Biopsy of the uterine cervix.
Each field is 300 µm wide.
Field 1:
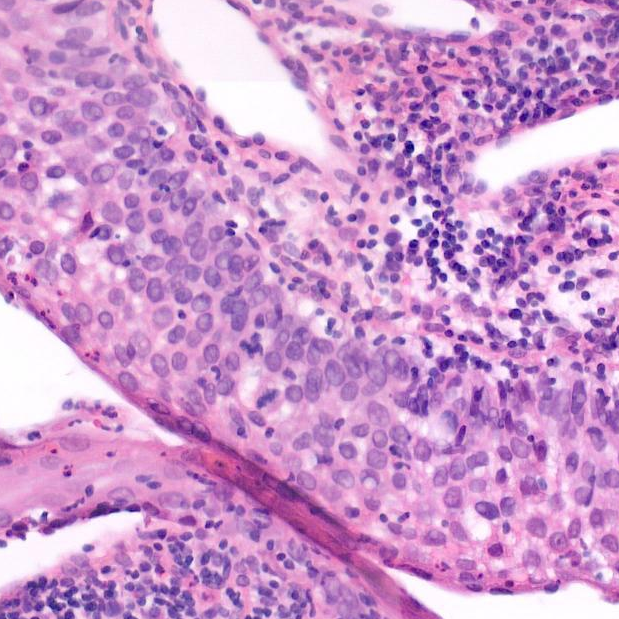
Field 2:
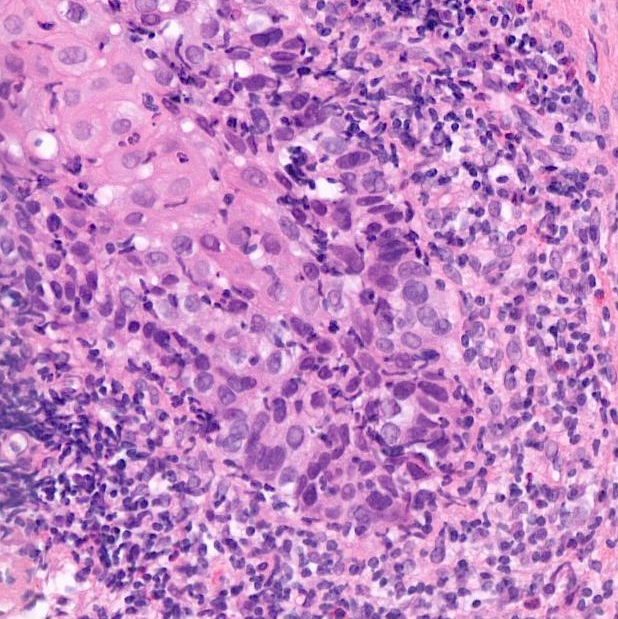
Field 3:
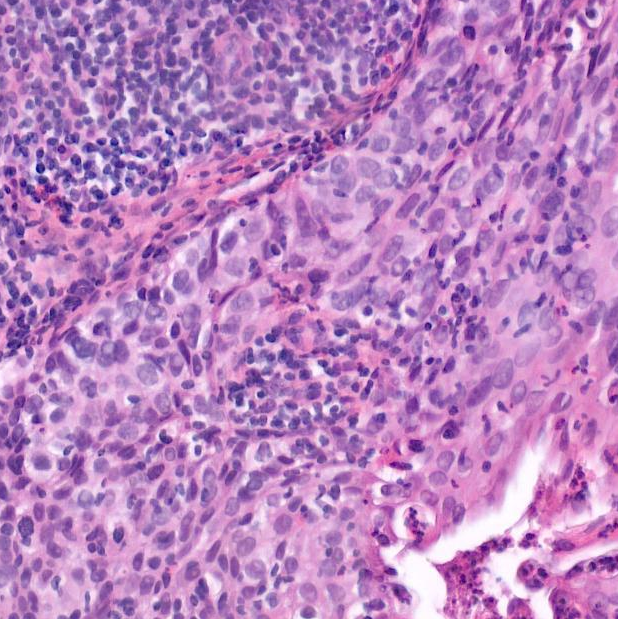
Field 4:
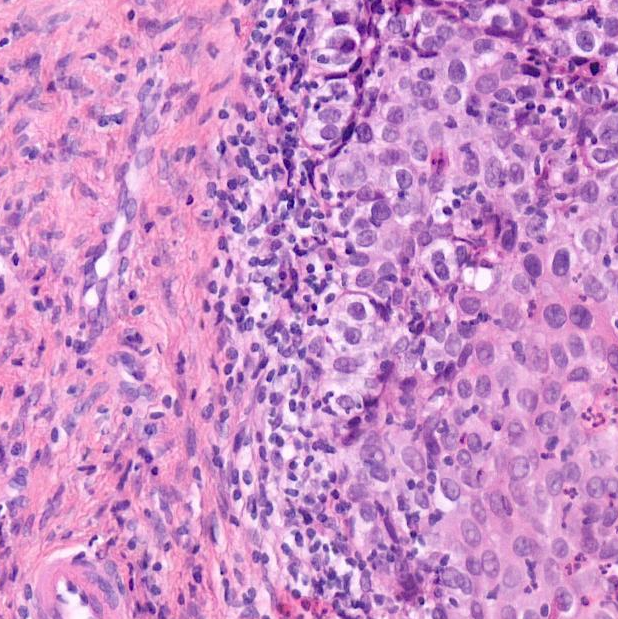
Field 1: high-grade squamous intraepithelial lesion.
Field 2: invasive cancer (squamous carcinoma).
Field 3: invasive cancer (squamous carcinoma).
Field 4: invasive cancer (squamous carcinoma).